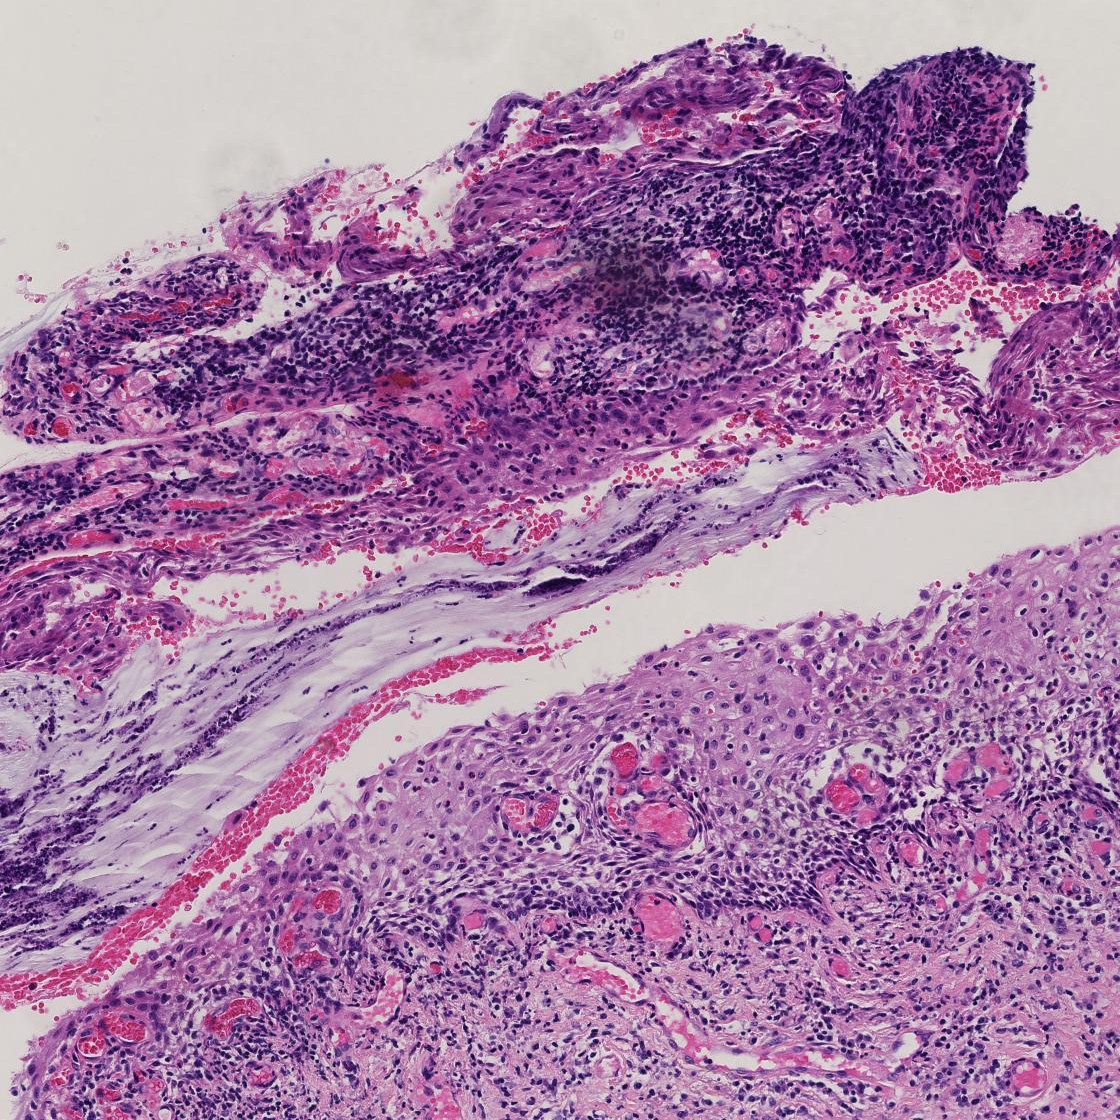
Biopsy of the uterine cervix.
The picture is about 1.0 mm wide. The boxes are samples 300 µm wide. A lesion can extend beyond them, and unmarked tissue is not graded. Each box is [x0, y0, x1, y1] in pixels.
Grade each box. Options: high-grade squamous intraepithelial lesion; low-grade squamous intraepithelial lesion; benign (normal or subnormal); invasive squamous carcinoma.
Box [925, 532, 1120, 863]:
Low-grade squamous intraepithelial lesion.
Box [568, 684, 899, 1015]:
Low-grade squamous intraepithelial lesion.